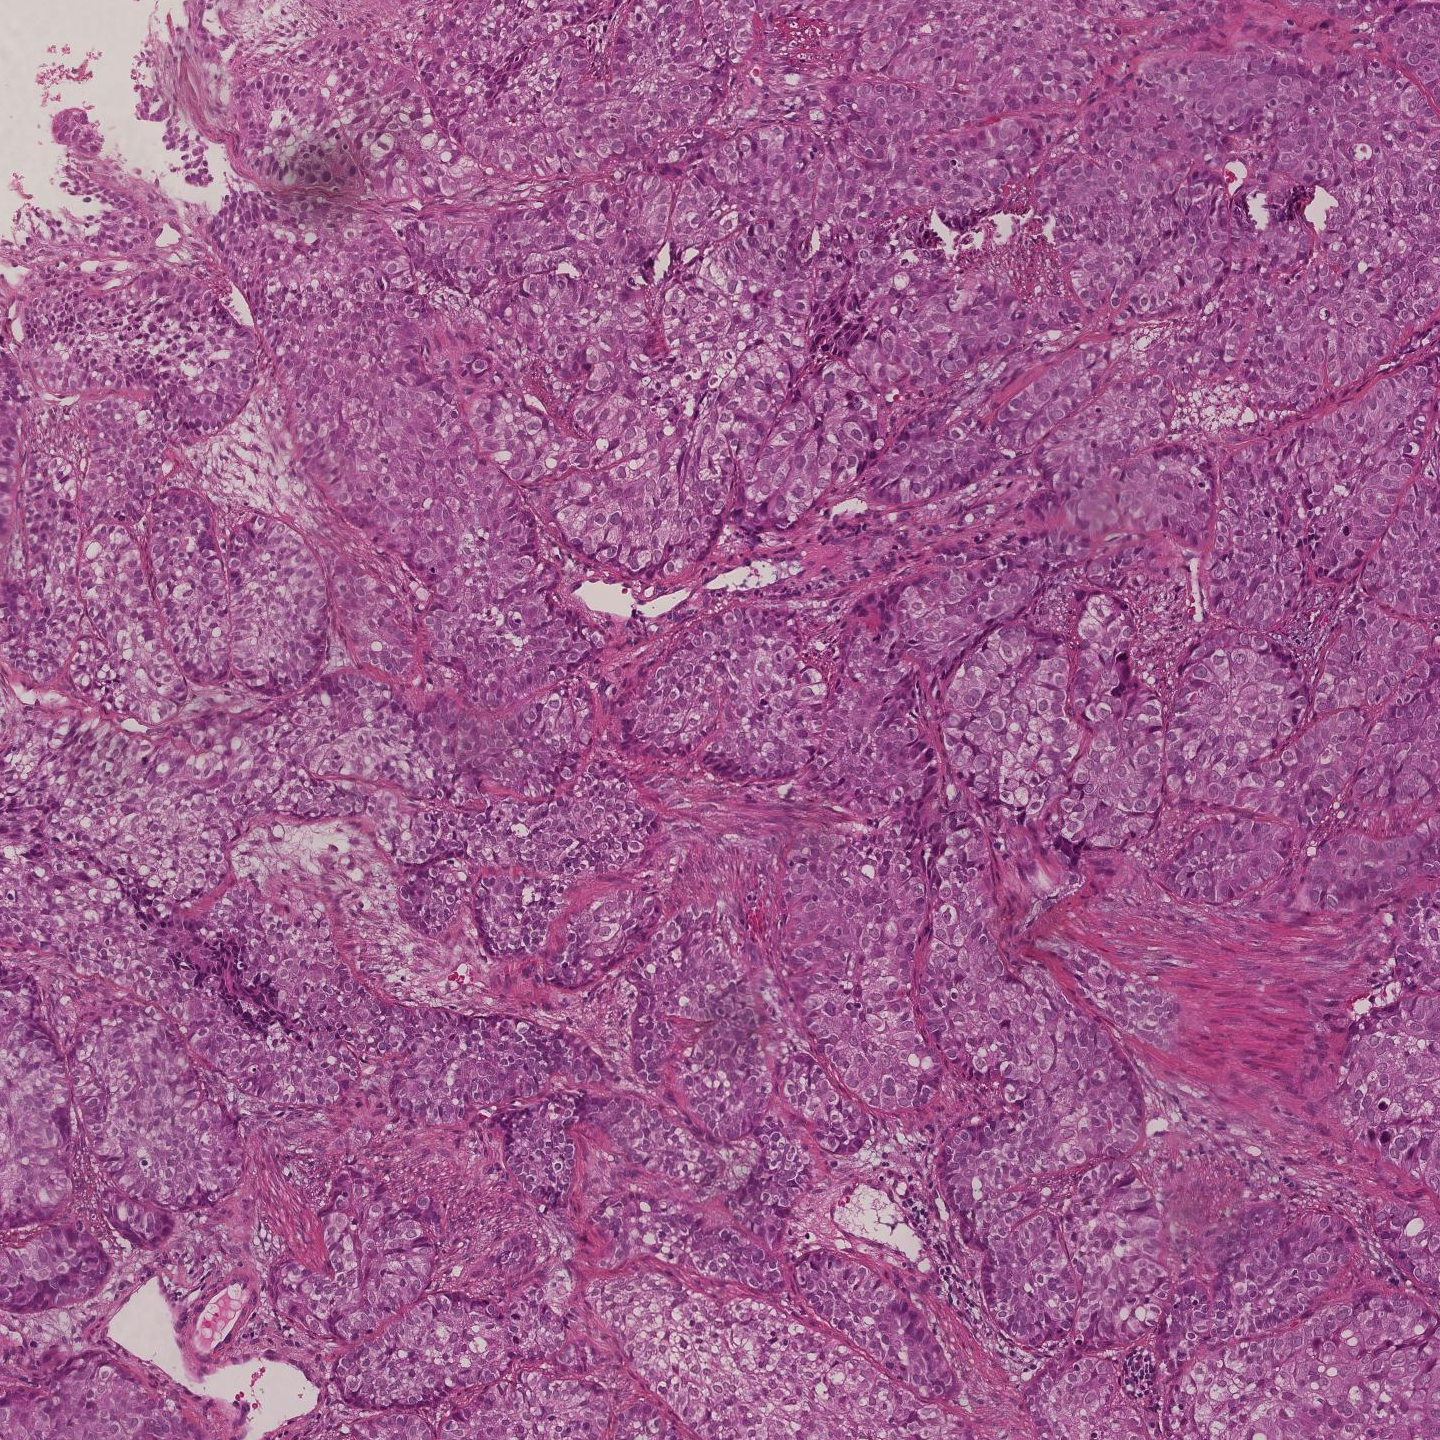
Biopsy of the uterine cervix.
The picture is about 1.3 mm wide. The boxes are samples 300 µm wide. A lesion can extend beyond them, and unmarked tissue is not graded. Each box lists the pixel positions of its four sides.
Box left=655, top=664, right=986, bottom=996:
Invasive squamous carcinoma.